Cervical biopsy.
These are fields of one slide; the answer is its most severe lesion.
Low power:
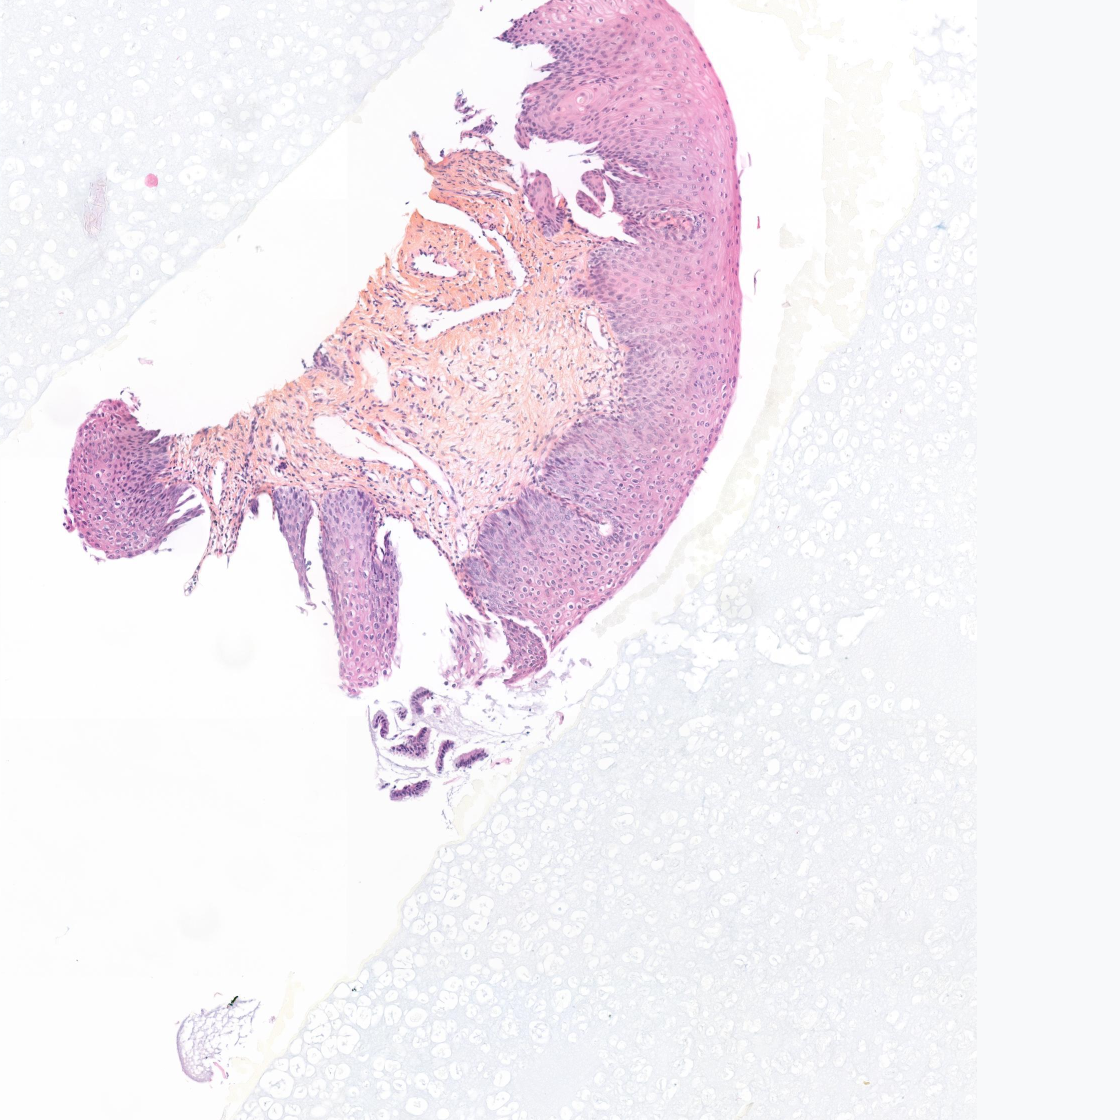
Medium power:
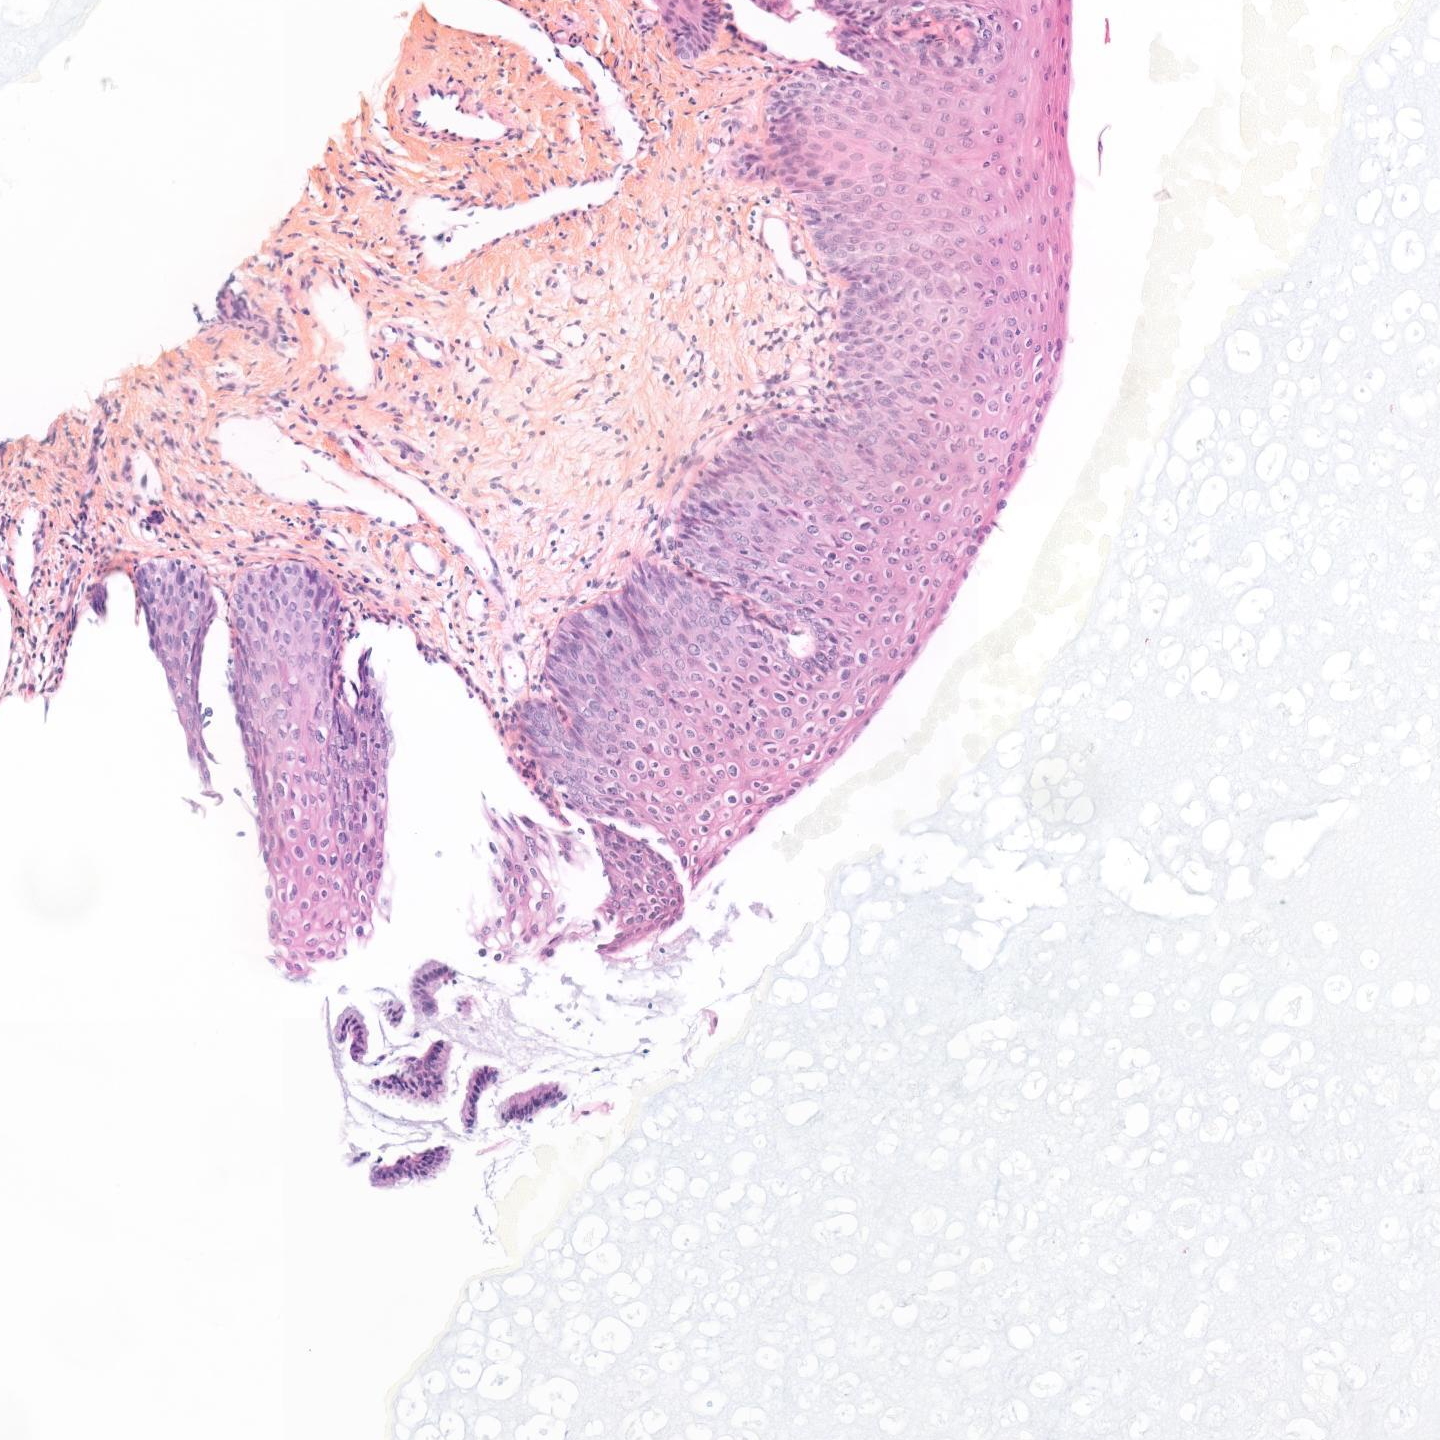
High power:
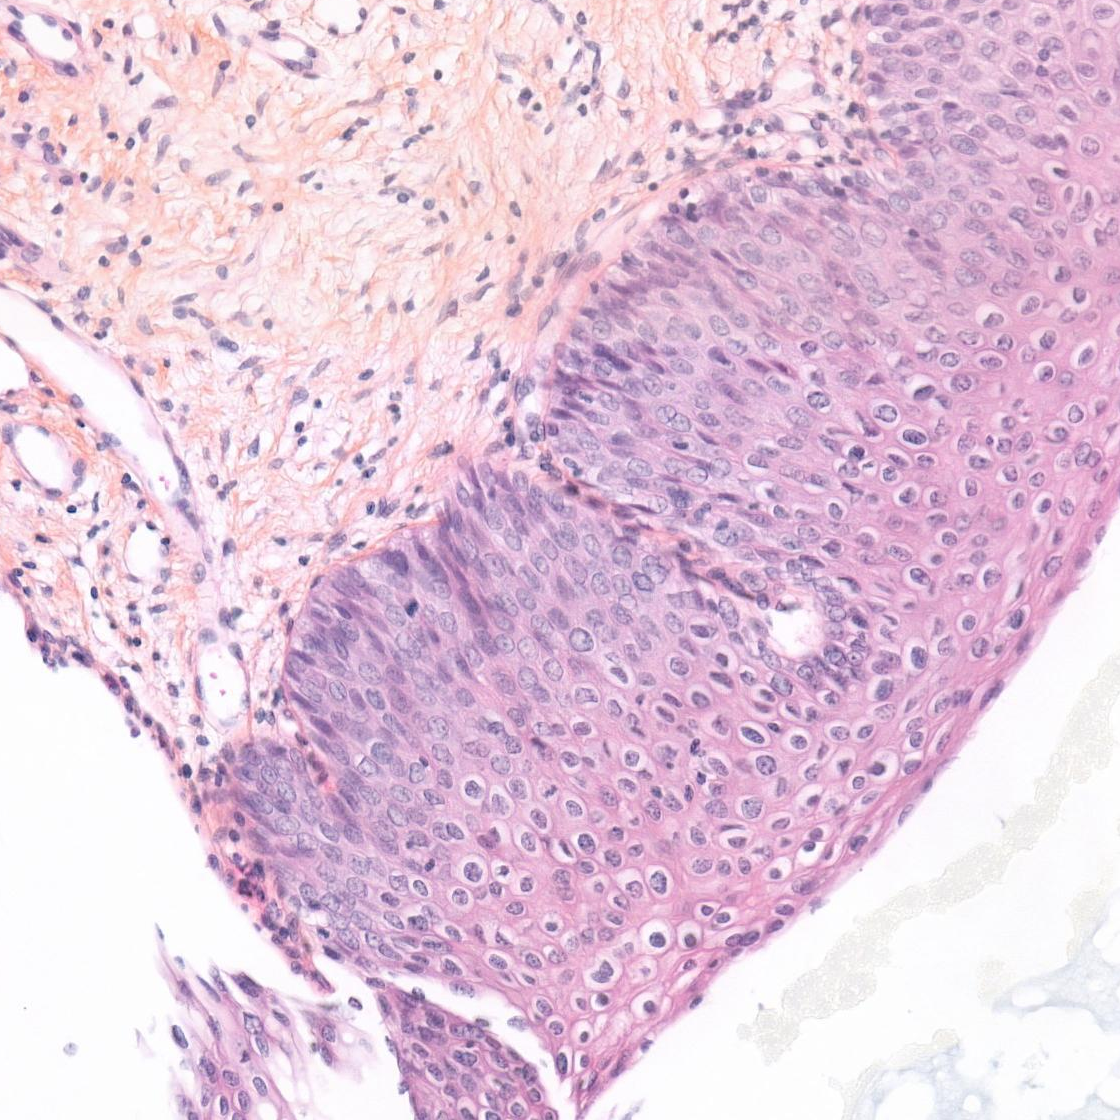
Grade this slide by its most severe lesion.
Most severe finding on the slide: HSIL (high-grade squamous intraepithelial lesion).